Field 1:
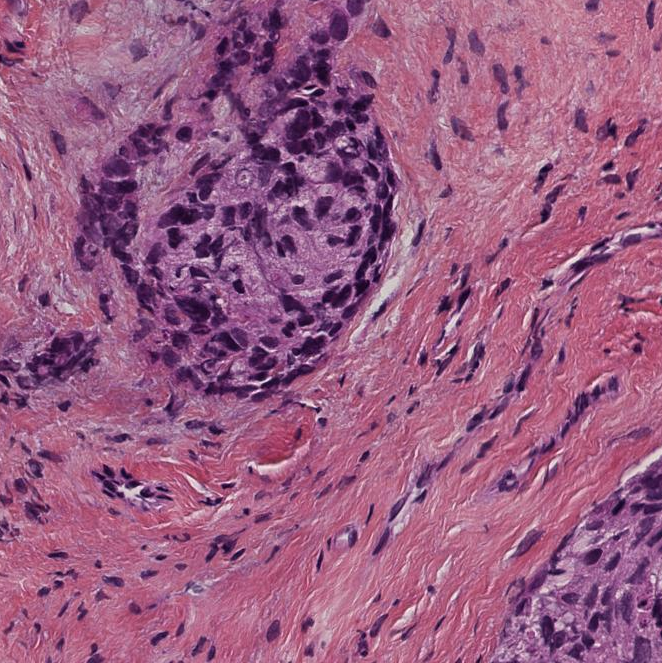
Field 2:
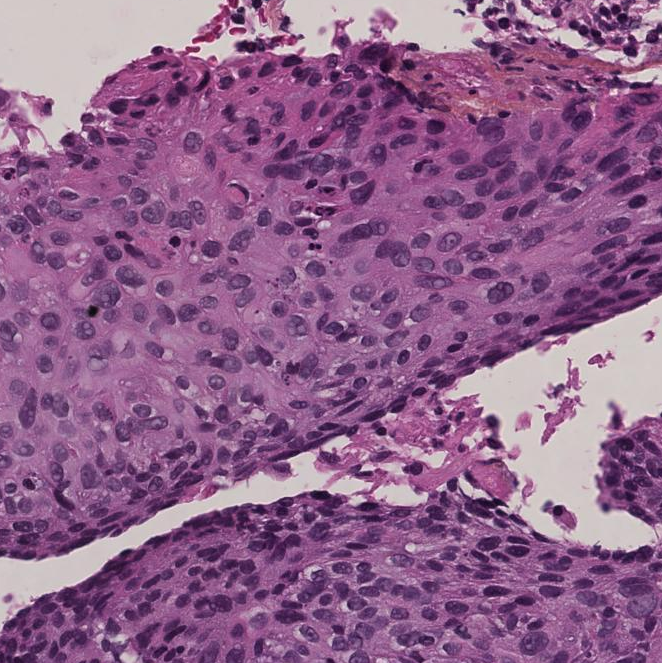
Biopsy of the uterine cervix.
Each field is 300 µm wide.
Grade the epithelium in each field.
Field 1: invasive cancer (squamous carcinoma).
Field 2: high-grade squamous intraepithelial lesion.